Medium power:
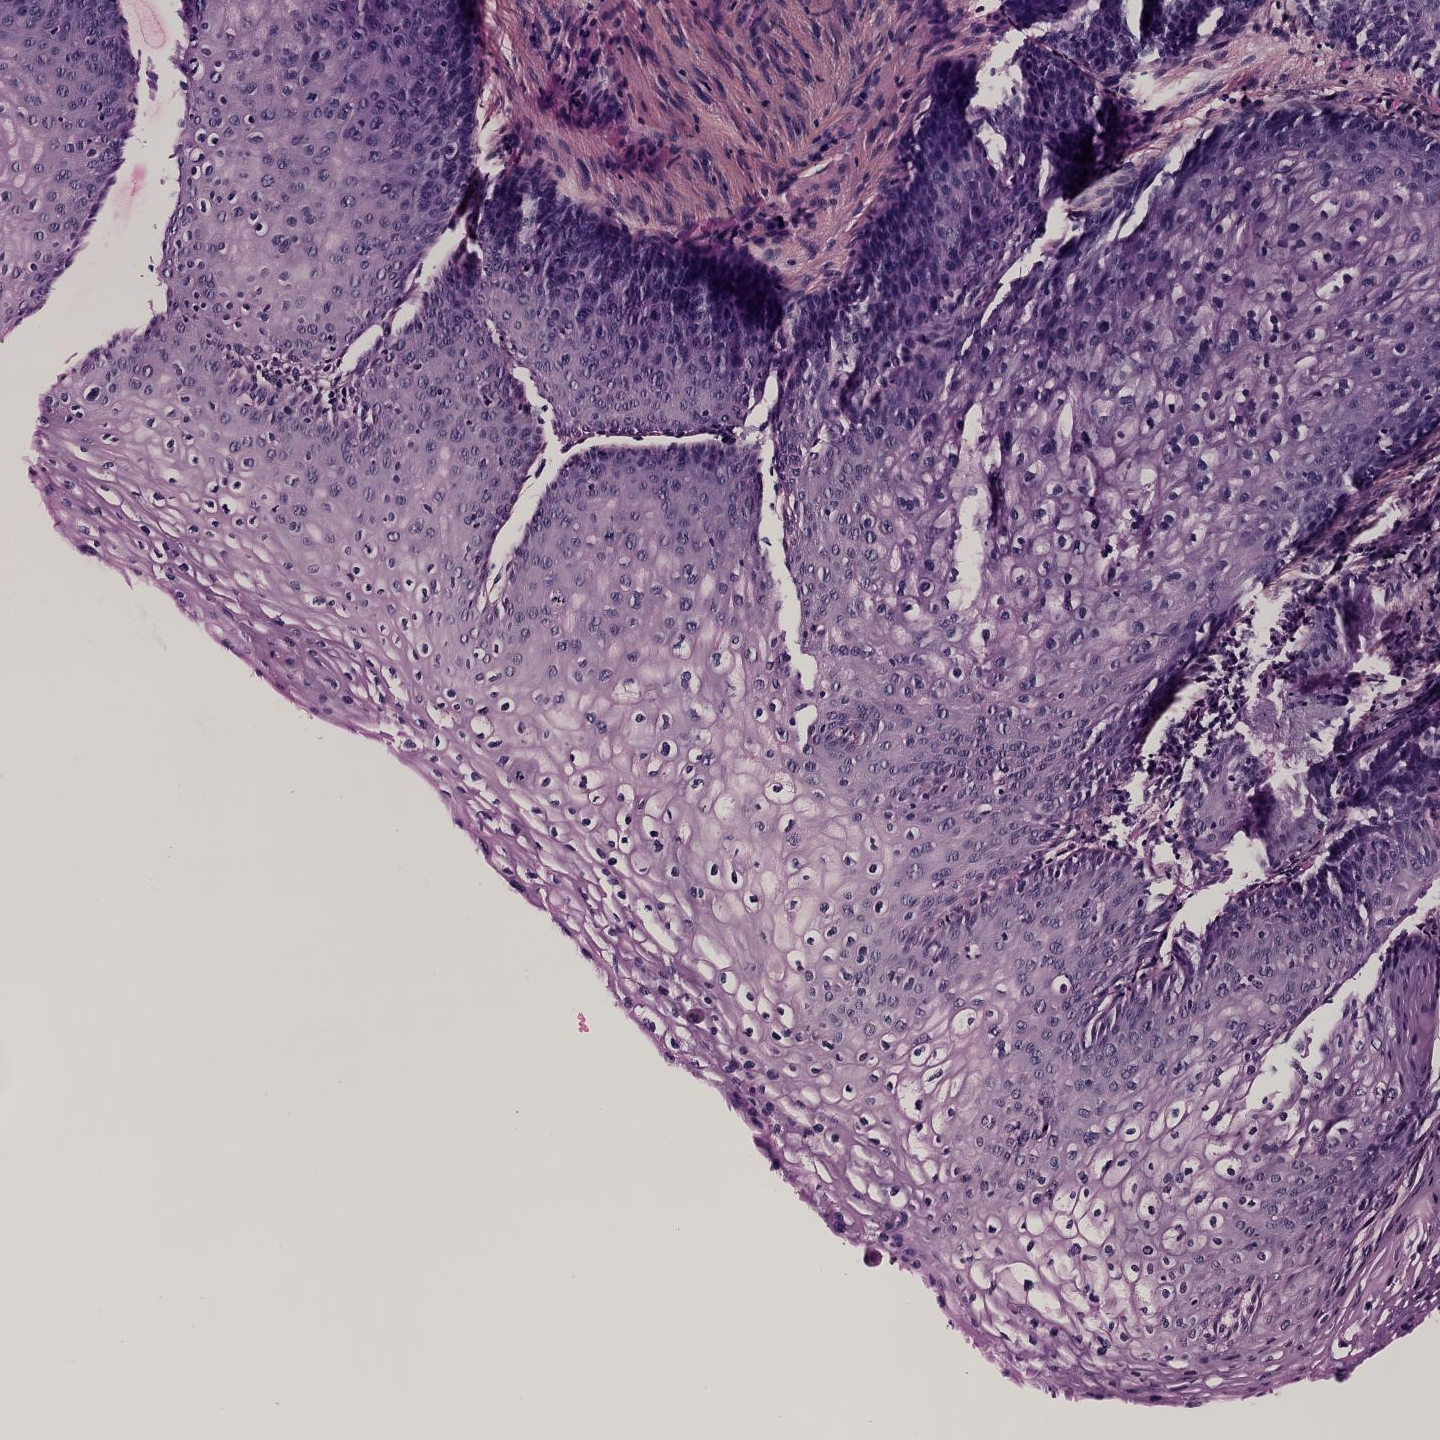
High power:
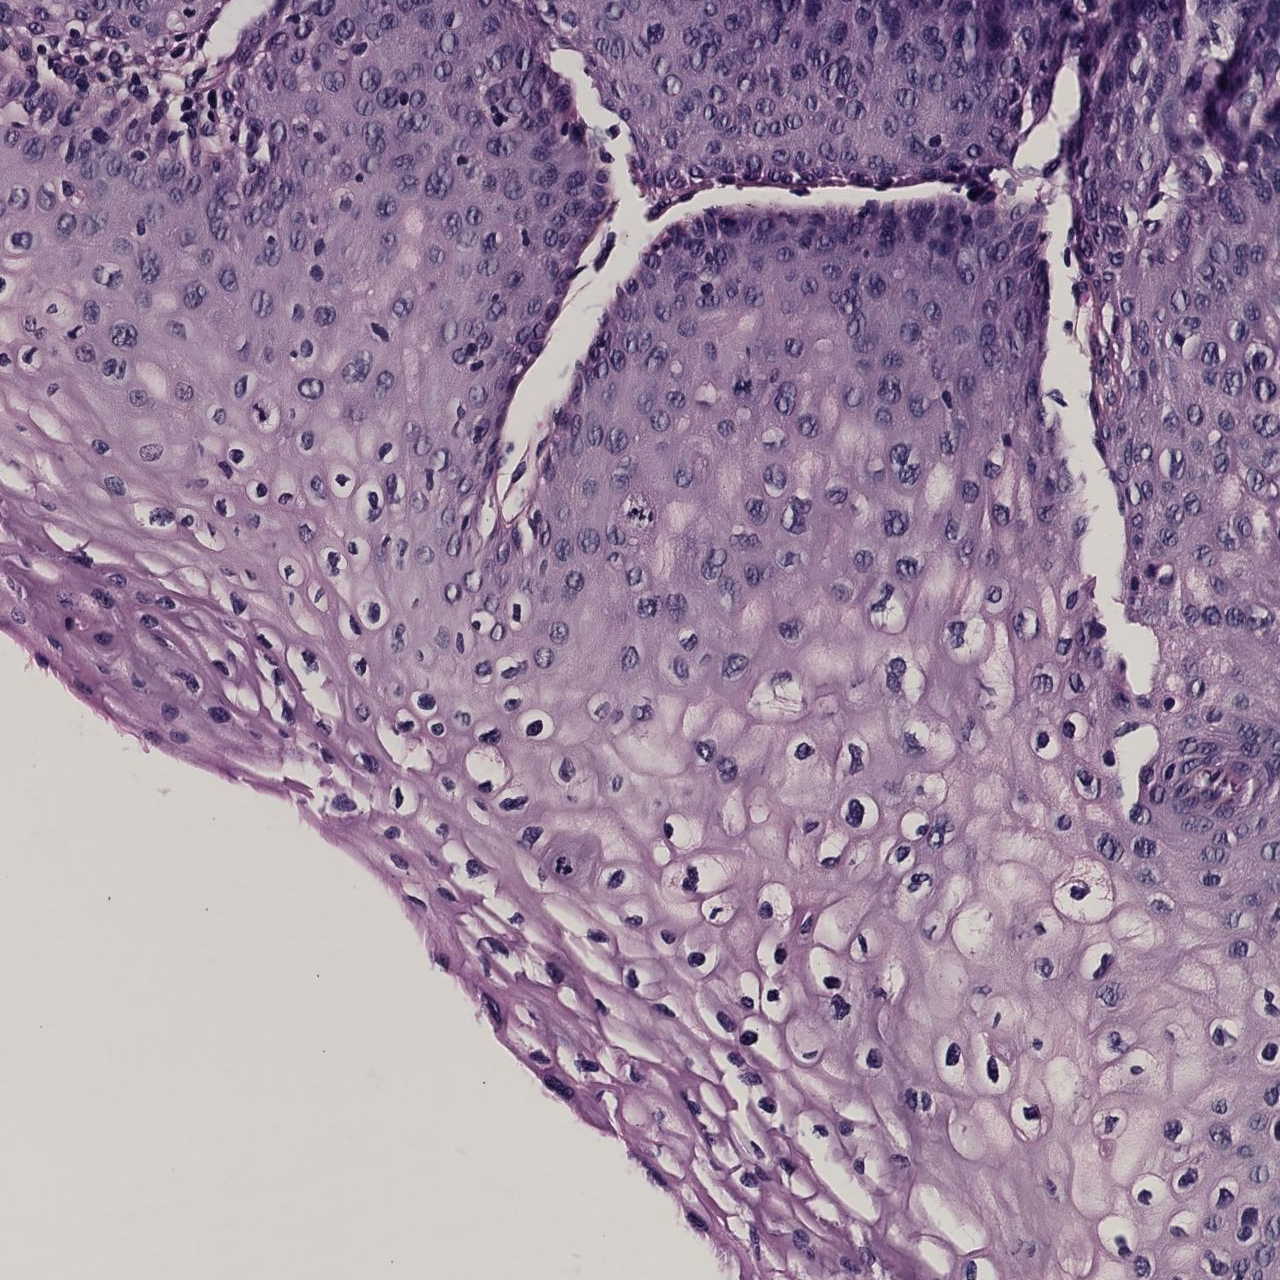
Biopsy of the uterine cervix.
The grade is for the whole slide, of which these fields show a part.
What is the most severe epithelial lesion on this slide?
Most severe finding on the slide: LSIL (low-grade squamous intraepithelial lesion).